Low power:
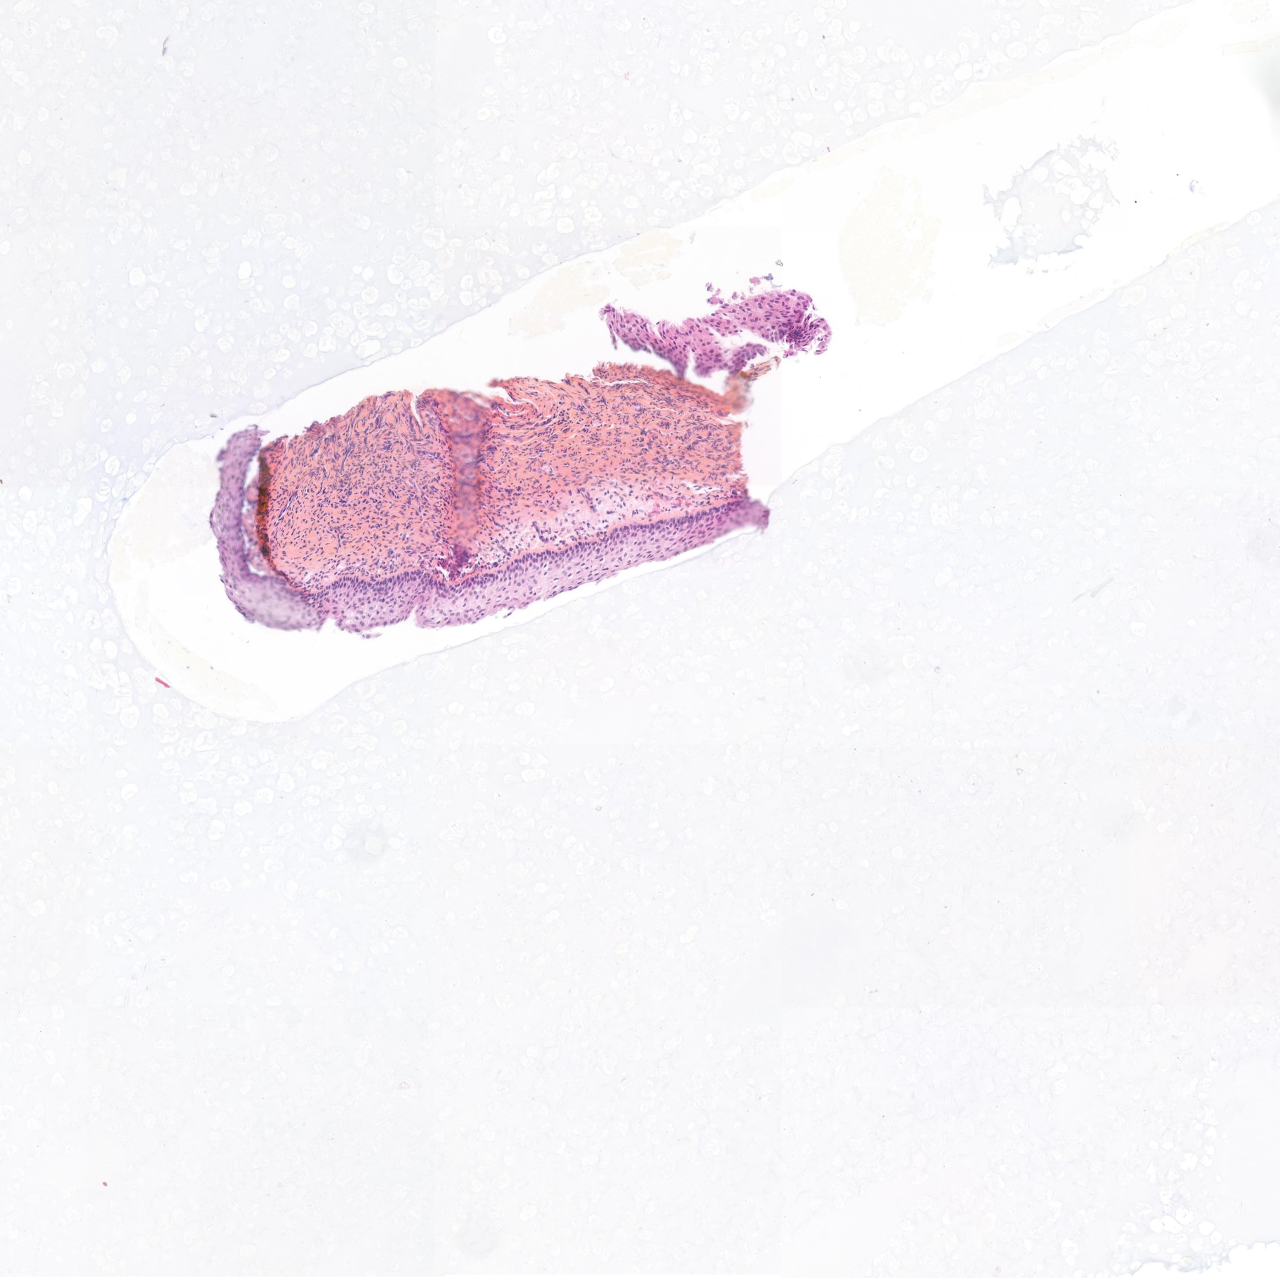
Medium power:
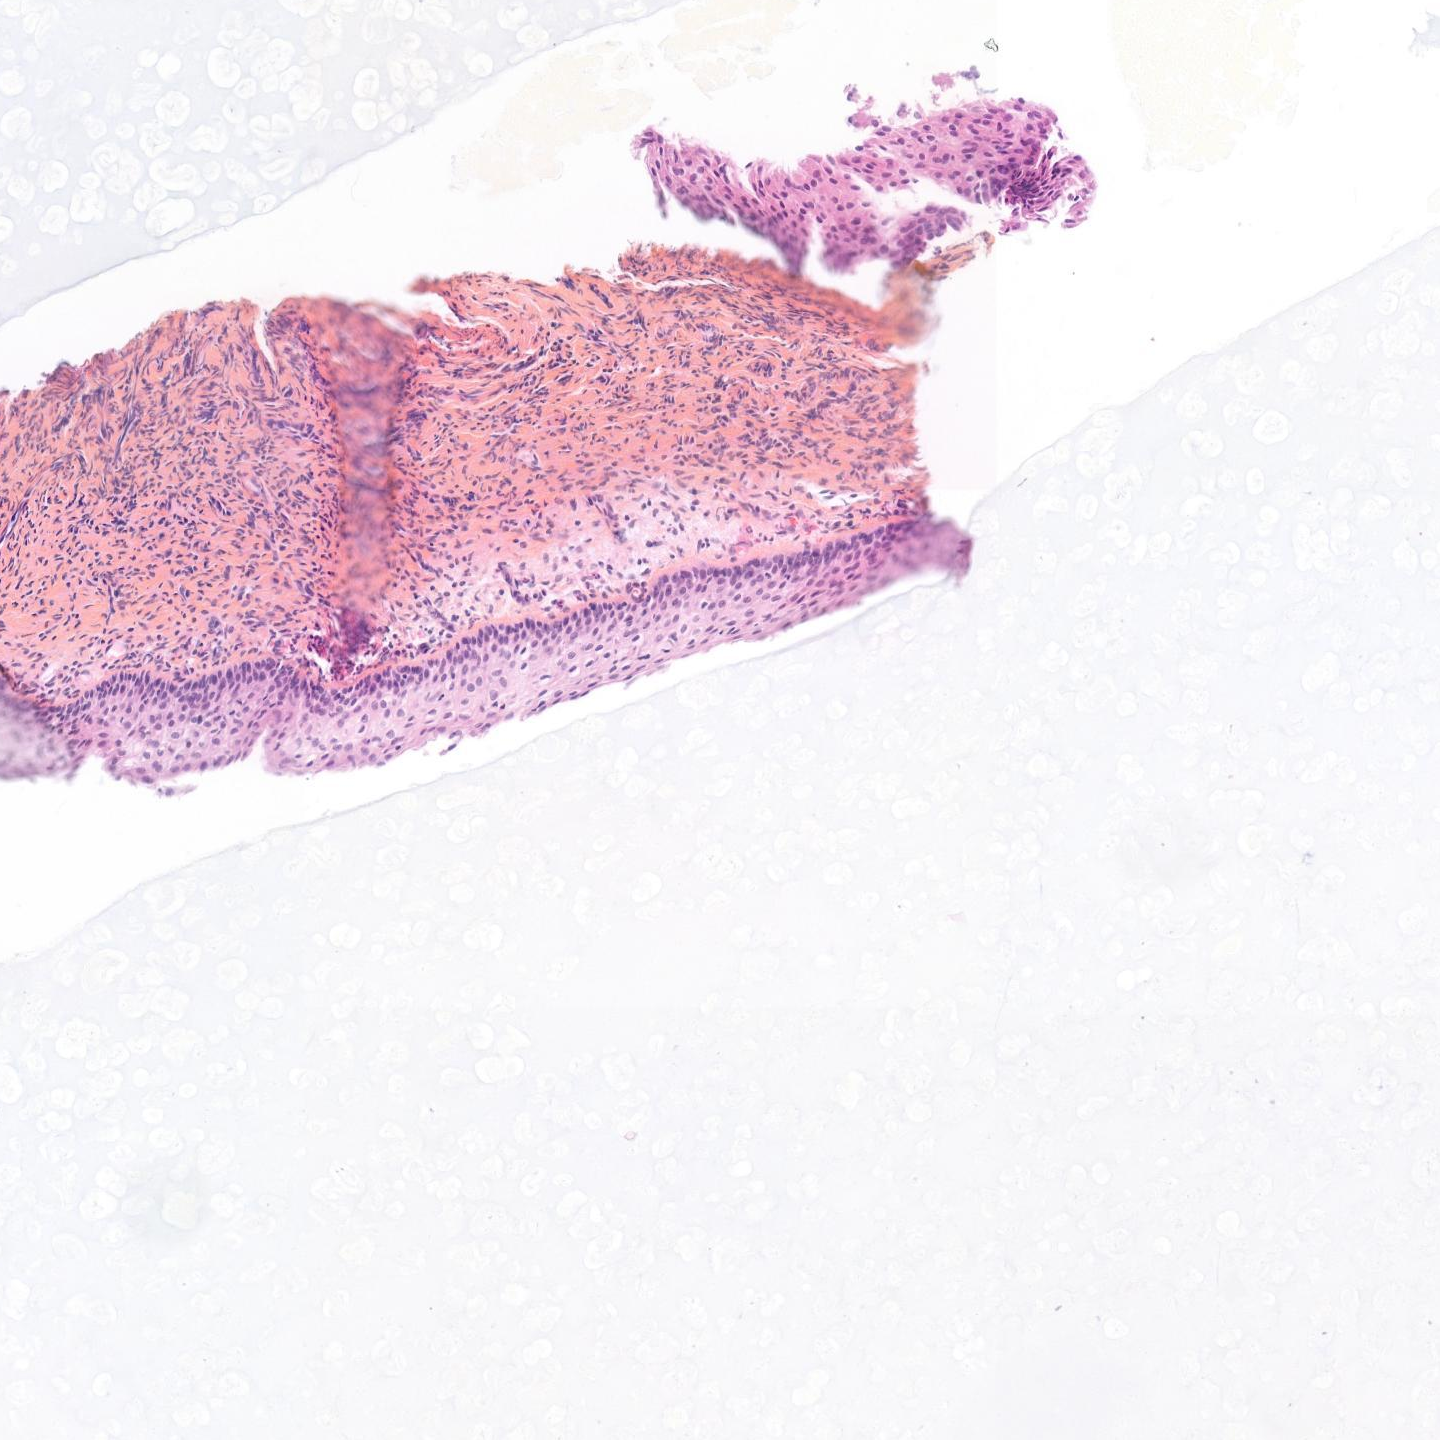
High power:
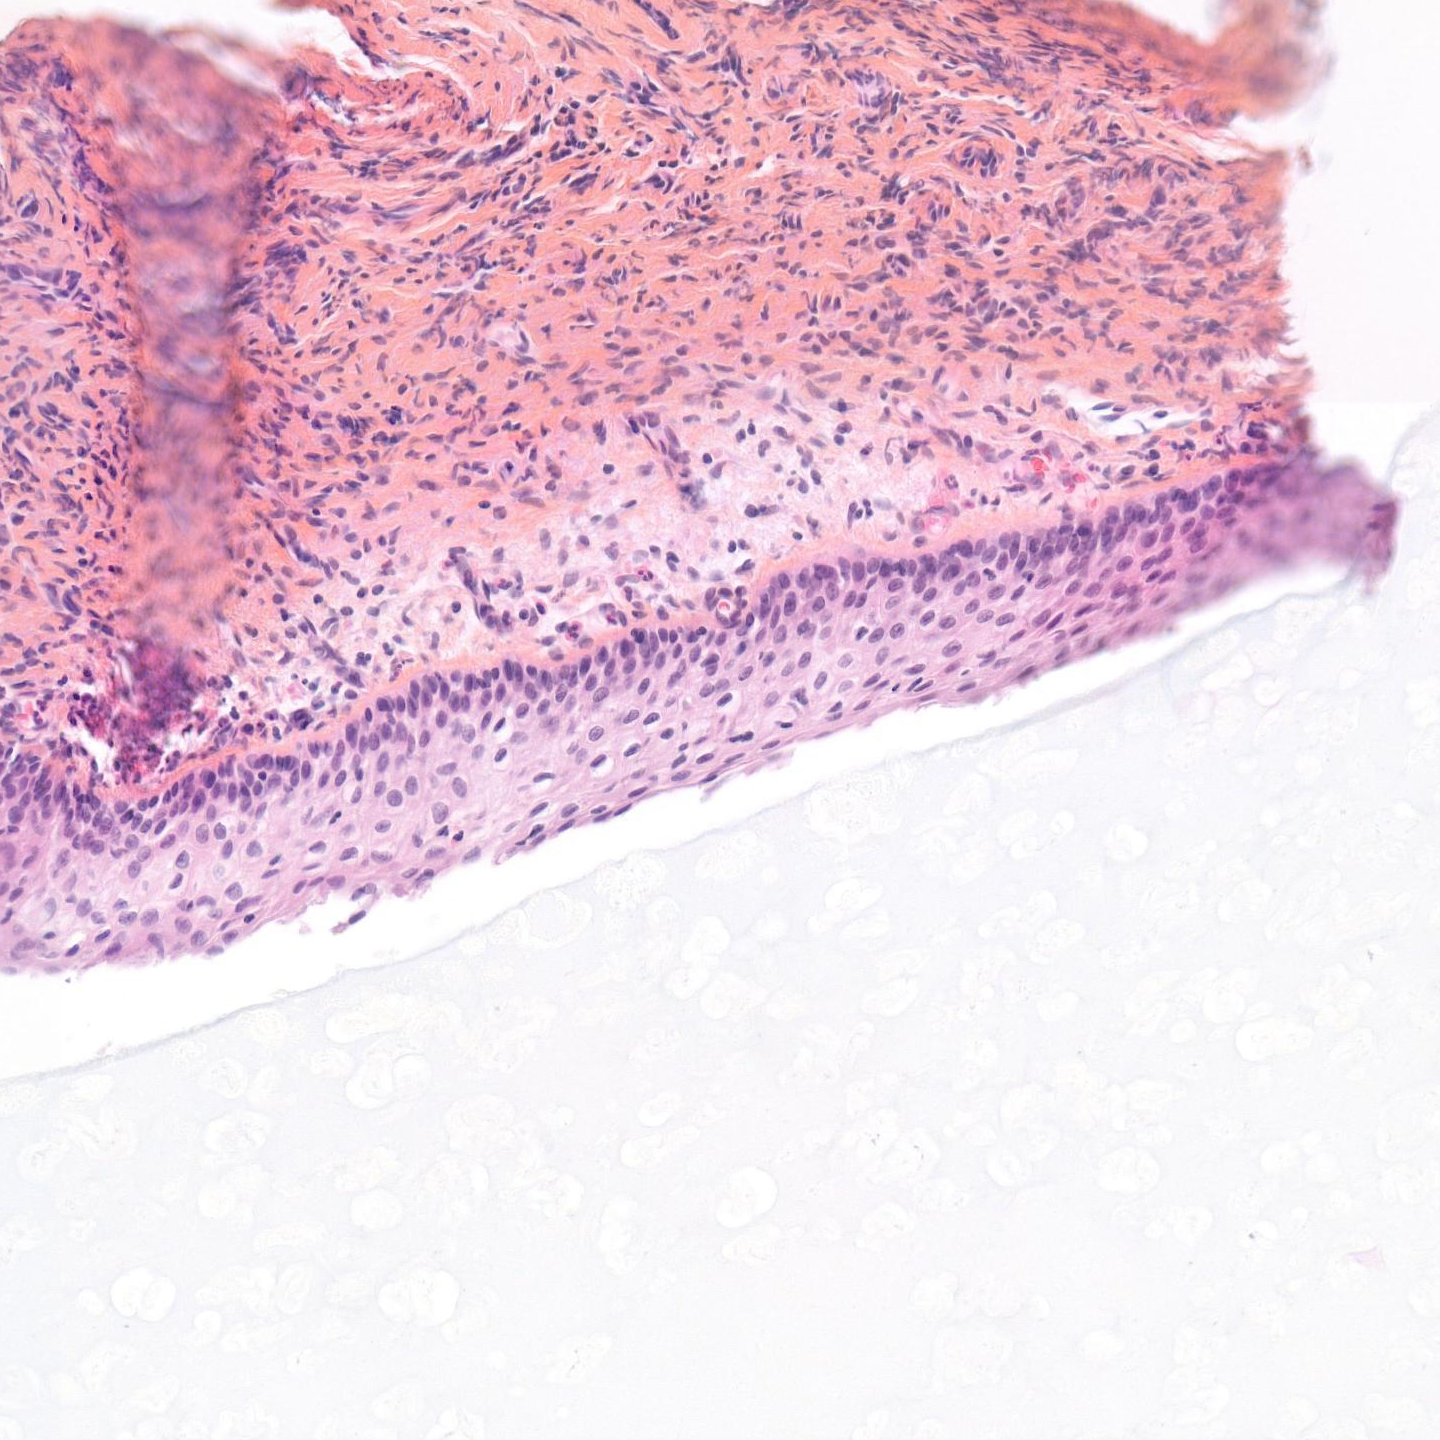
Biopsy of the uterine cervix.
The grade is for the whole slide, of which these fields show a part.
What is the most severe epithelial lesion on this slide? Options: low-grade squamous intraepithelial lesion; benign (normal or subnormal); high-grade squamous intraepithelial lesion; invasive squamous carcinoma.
Benign (normal or subnormal).